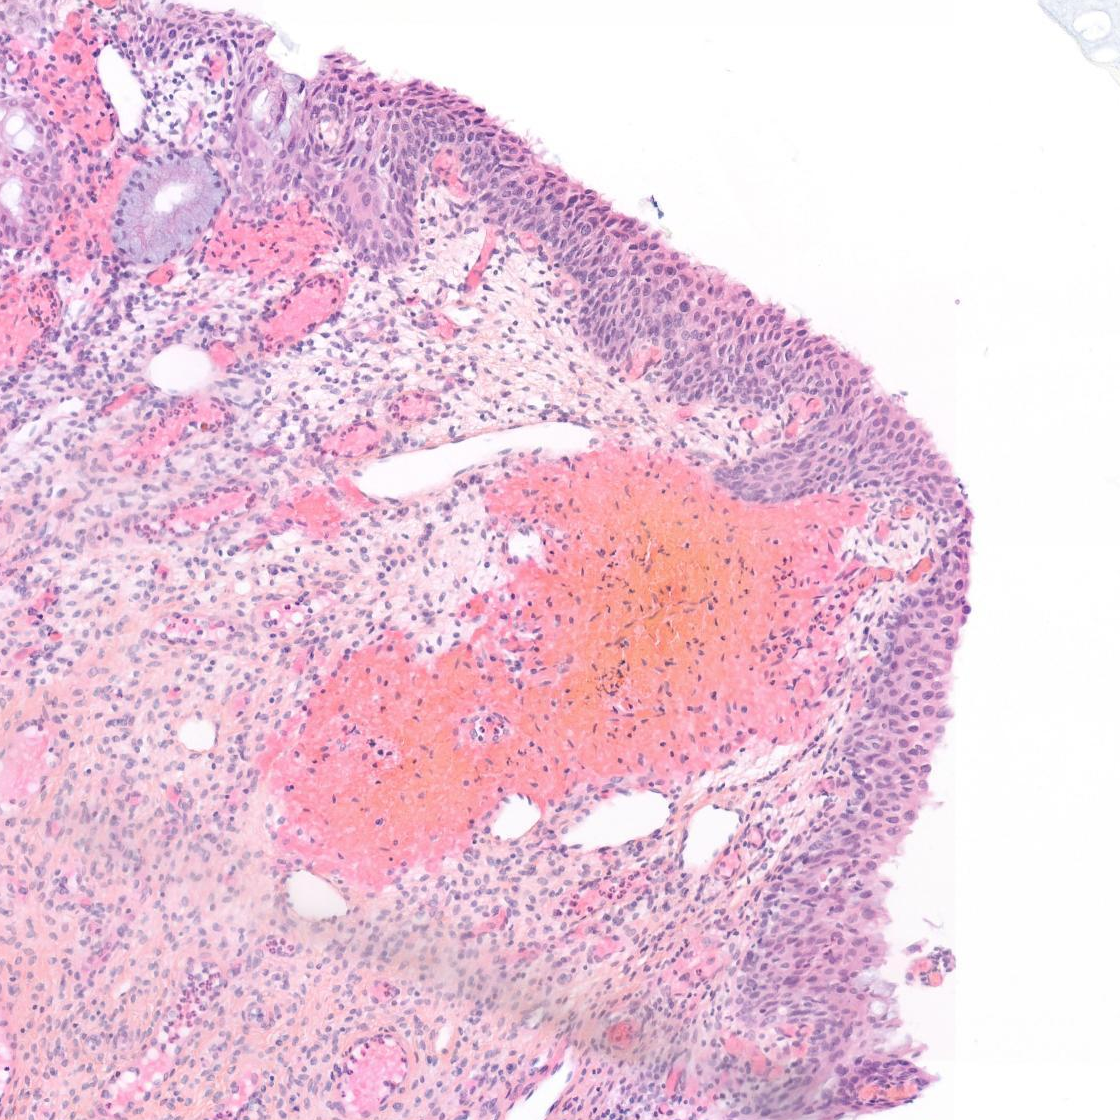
Biopsy of the uterine cervix.
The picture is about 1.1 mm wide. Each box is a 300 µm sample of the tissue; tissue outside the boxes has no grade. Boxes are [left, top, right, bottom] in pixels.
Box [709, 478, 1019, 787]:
HSIL (high-grade squamous intraepithelial lesion).
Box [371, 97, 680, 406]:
HSIL (high-grade squamous intraepithelial lesion).